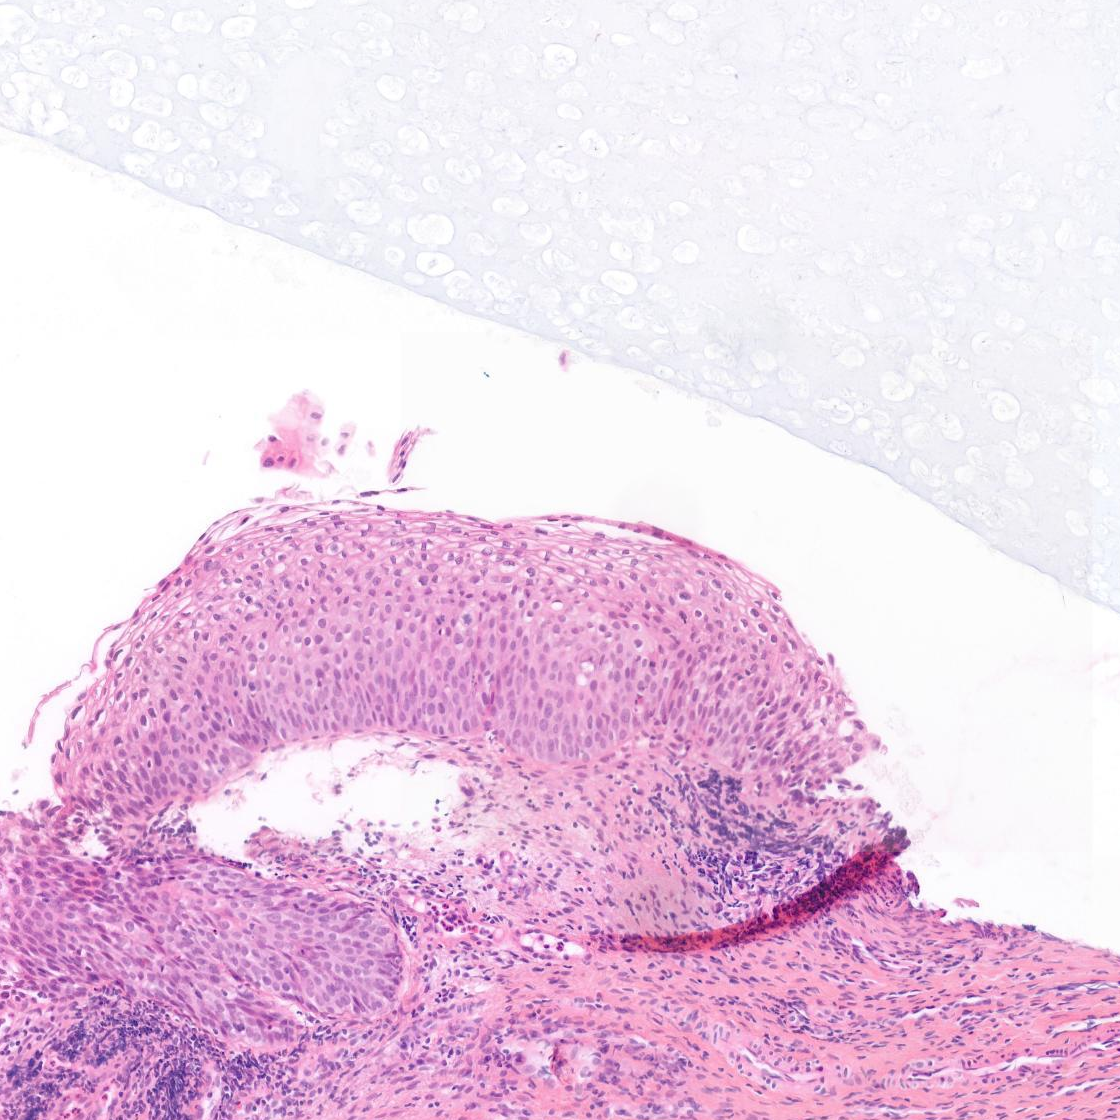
Cervical biopsy.
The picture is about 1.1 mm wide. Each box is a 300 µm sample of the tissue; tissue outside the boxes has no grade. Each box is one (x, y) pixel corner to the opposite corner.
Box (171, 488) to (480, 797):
HSIL (high-grade squamous intraepithelial lesion).
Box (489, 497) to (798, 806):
HSIL (high-grade squamous intraepithelial lesion).